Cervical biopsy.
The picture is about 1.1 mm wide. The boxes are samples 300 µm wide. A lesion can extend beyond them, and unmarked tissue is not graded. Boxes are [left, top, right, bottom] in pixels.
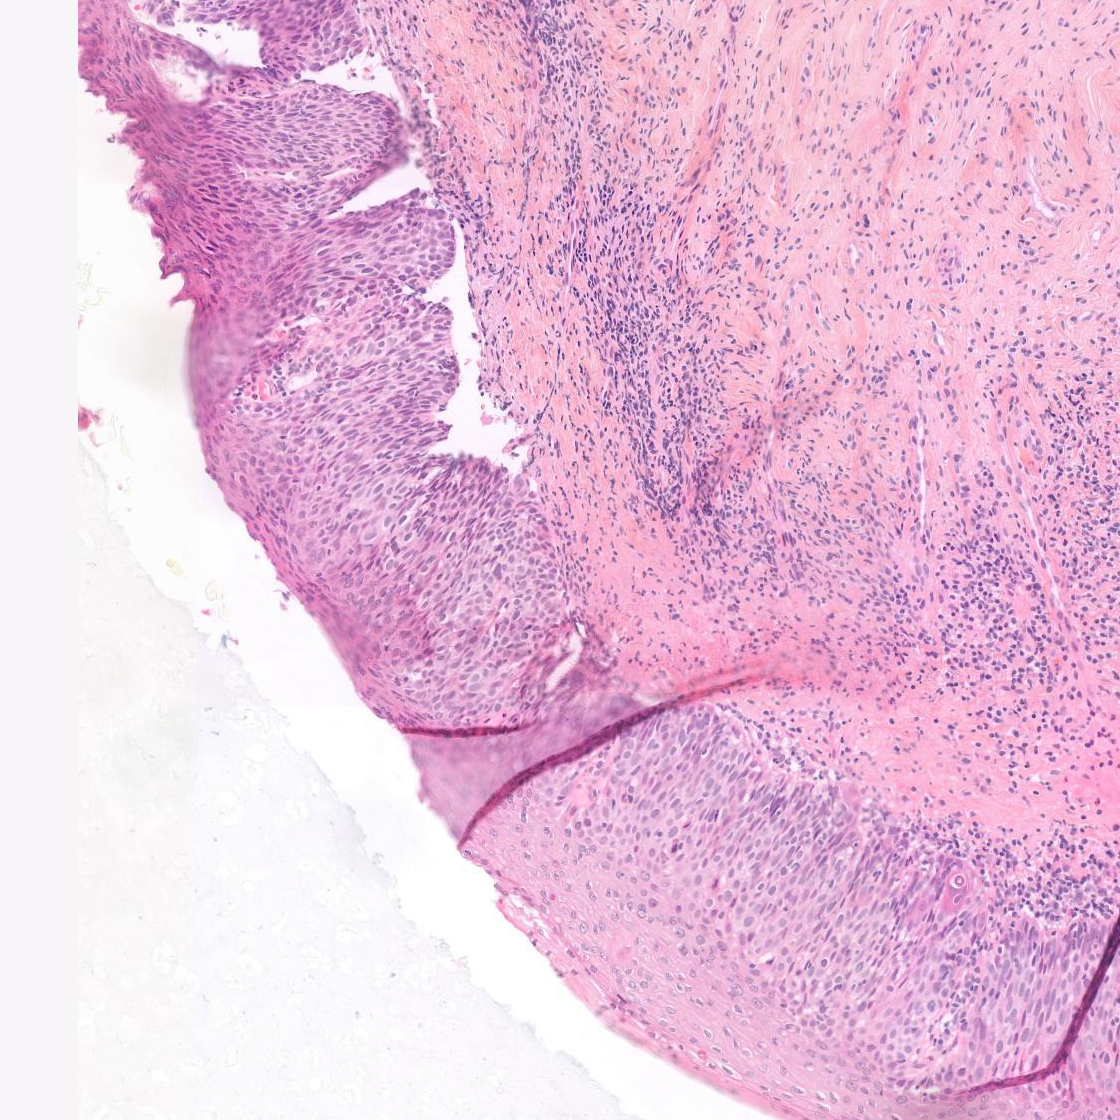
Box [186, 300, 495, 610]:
HSIL (high-grade squamous intraepithelial lesion).
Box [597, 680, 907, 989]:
HSIL (high-grade squamous intraepithelial lesion).